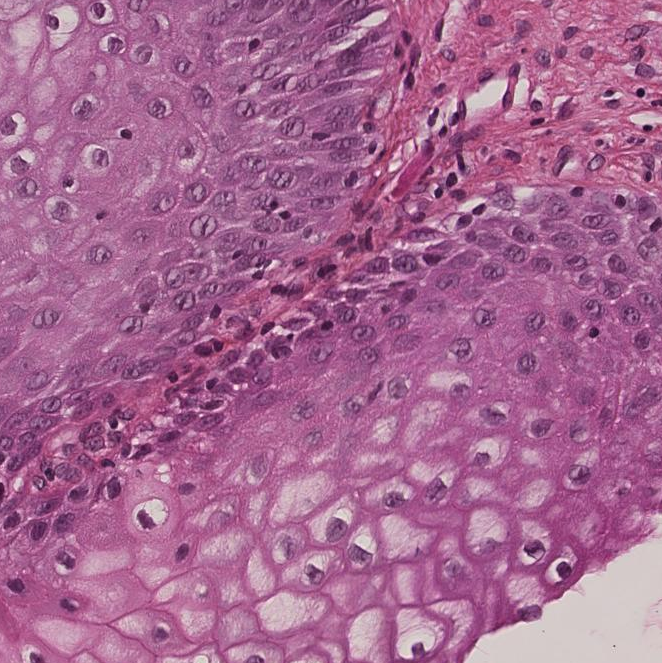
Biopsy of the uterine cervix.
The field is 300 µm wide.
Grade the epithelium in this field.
Benign.